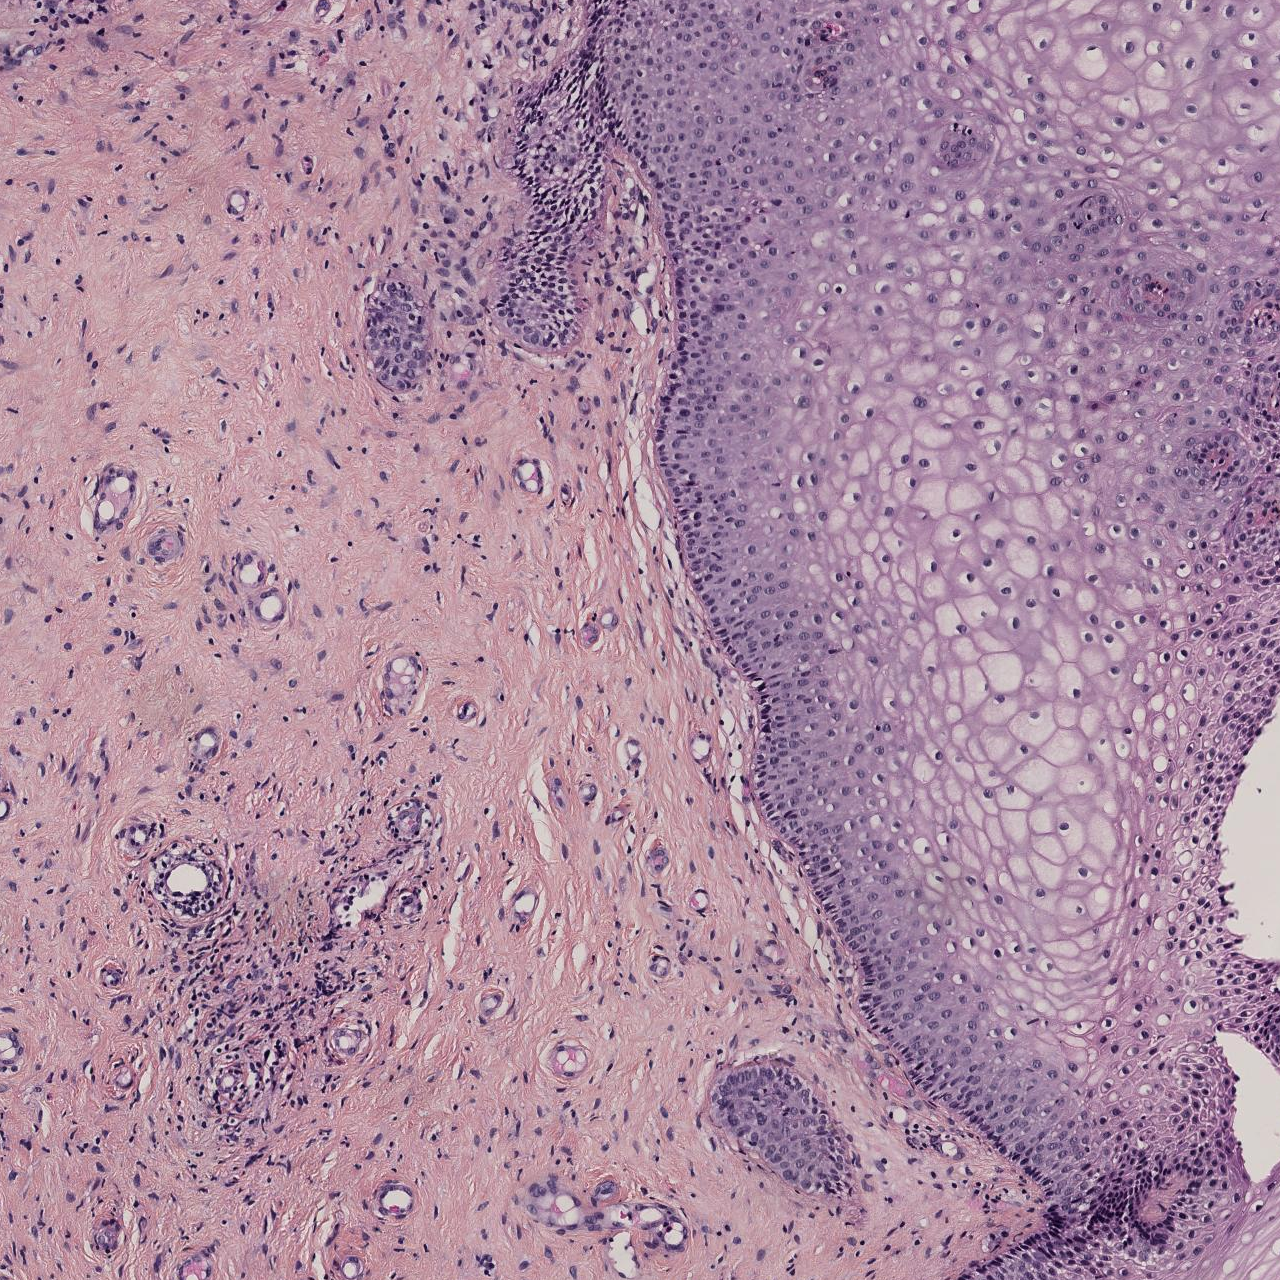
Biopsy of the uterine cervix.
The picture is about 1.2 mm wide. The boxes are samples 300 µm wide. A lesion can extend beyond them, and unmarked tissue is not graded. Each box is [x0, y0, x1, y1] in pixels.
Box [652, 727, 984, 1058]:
Benign (normal or subnormal).